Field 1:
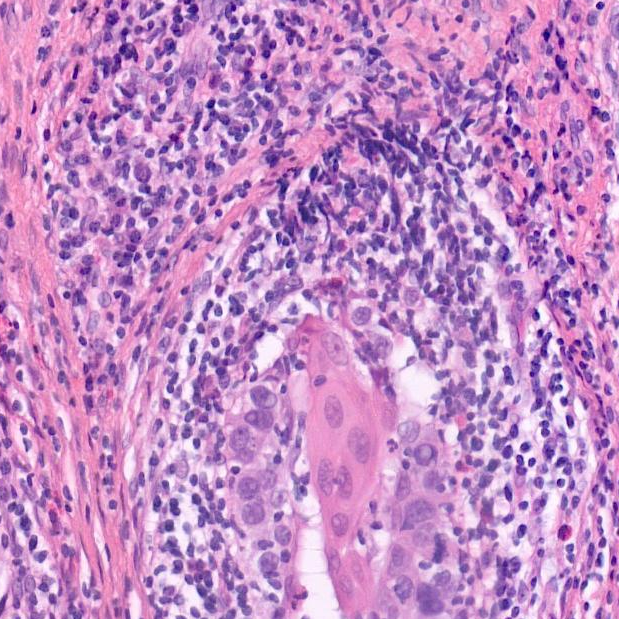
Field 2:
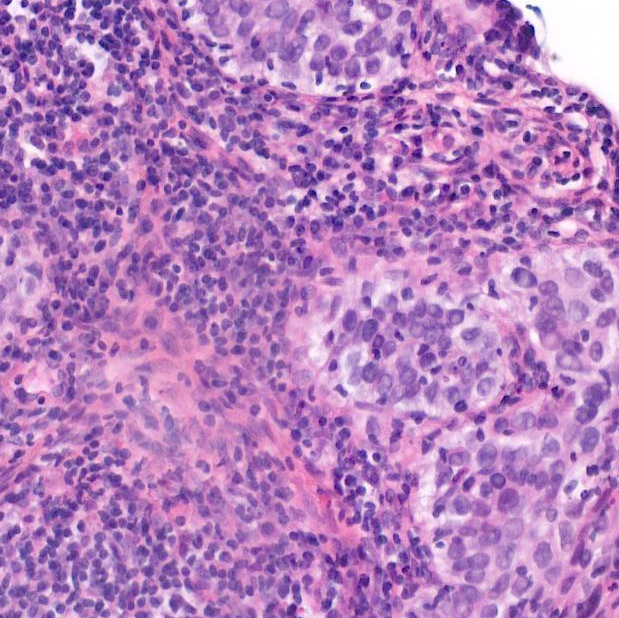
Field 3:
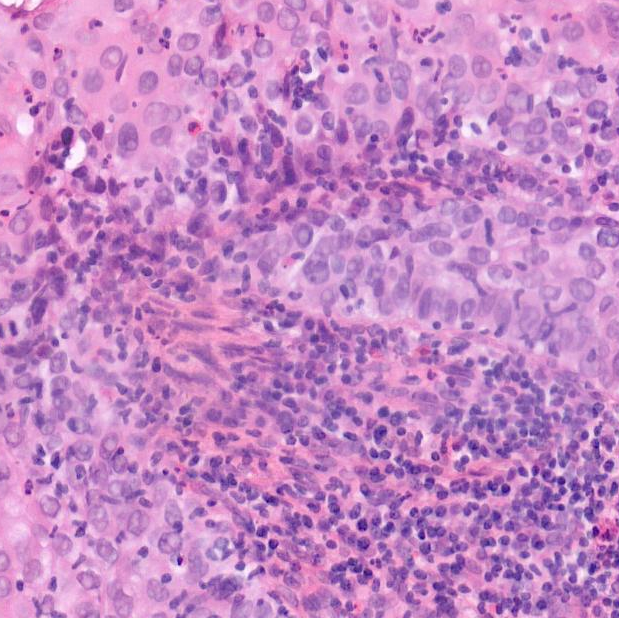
Biopsy of the uterine cervix.
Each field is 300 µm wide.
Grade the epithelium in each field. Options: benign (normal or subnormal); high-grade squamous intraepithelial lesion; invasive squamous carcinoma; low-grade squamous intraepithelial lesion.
Field 1: invasive squamous carcinoma.
Field 2: invasive squamous carcinoma.
Field 3: invasive squamous carcinoma.